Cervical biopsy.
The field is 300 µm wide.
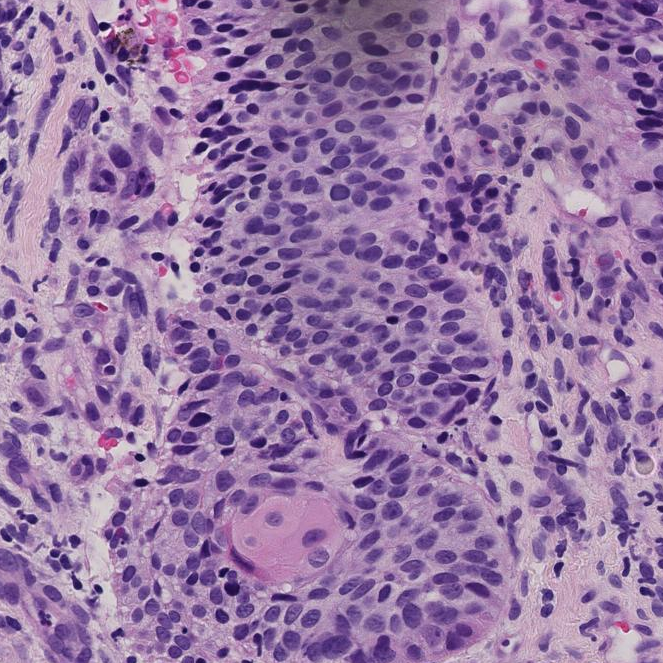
Invasive squamous carcinoma.